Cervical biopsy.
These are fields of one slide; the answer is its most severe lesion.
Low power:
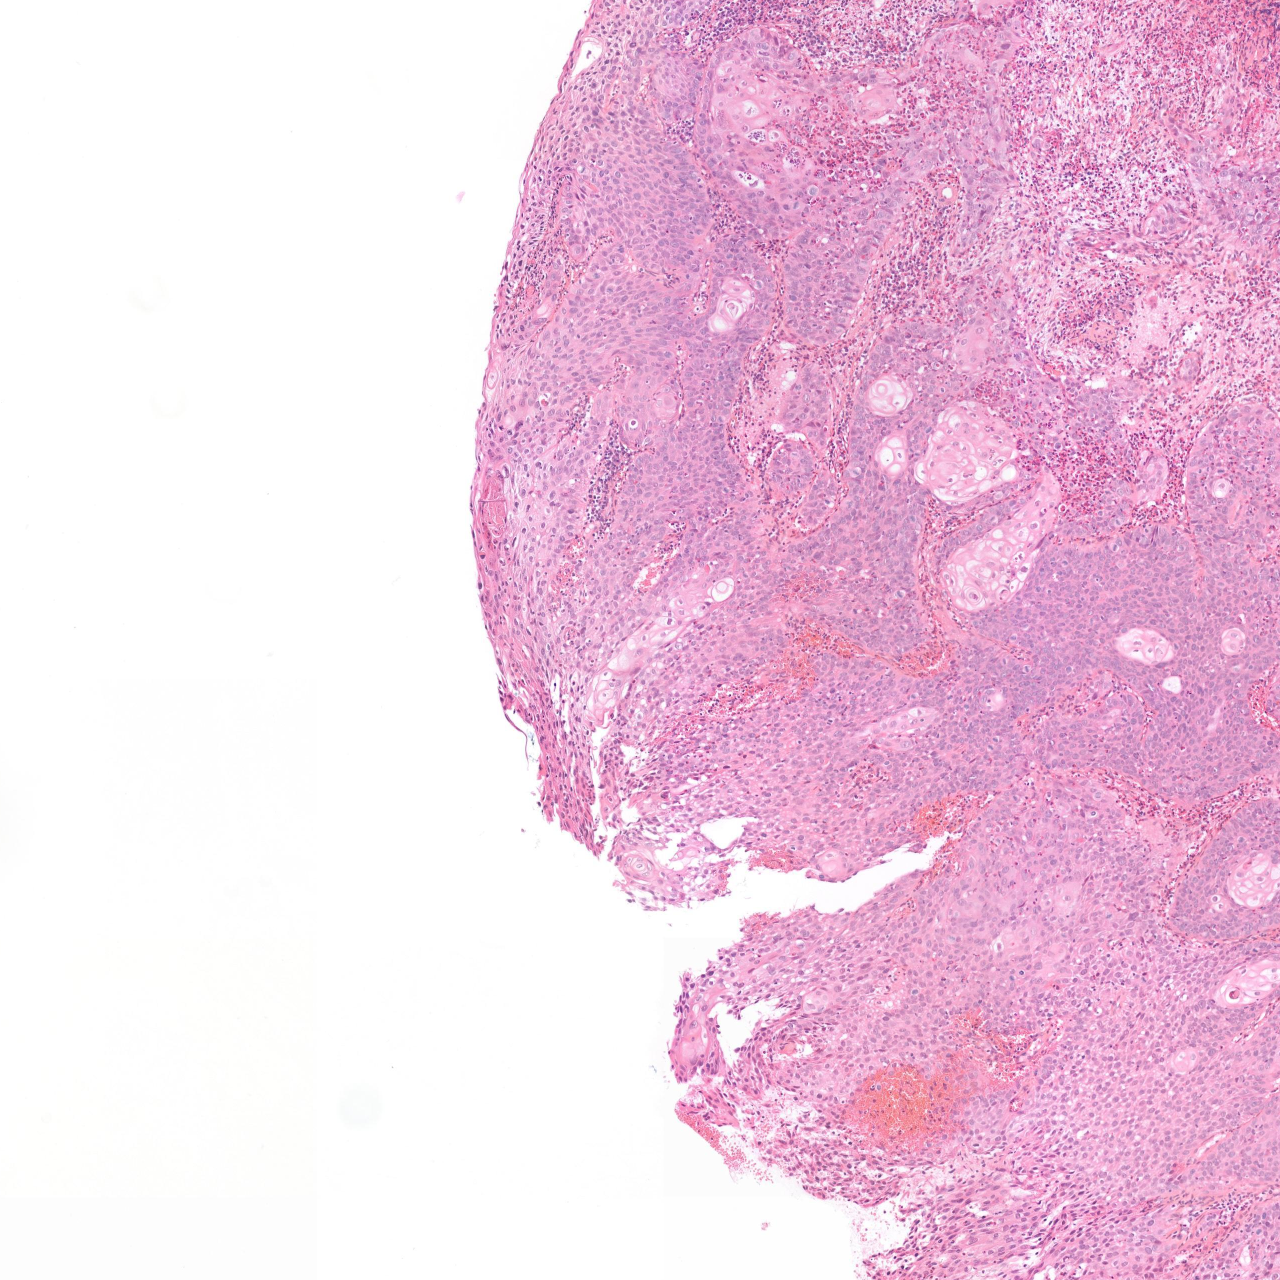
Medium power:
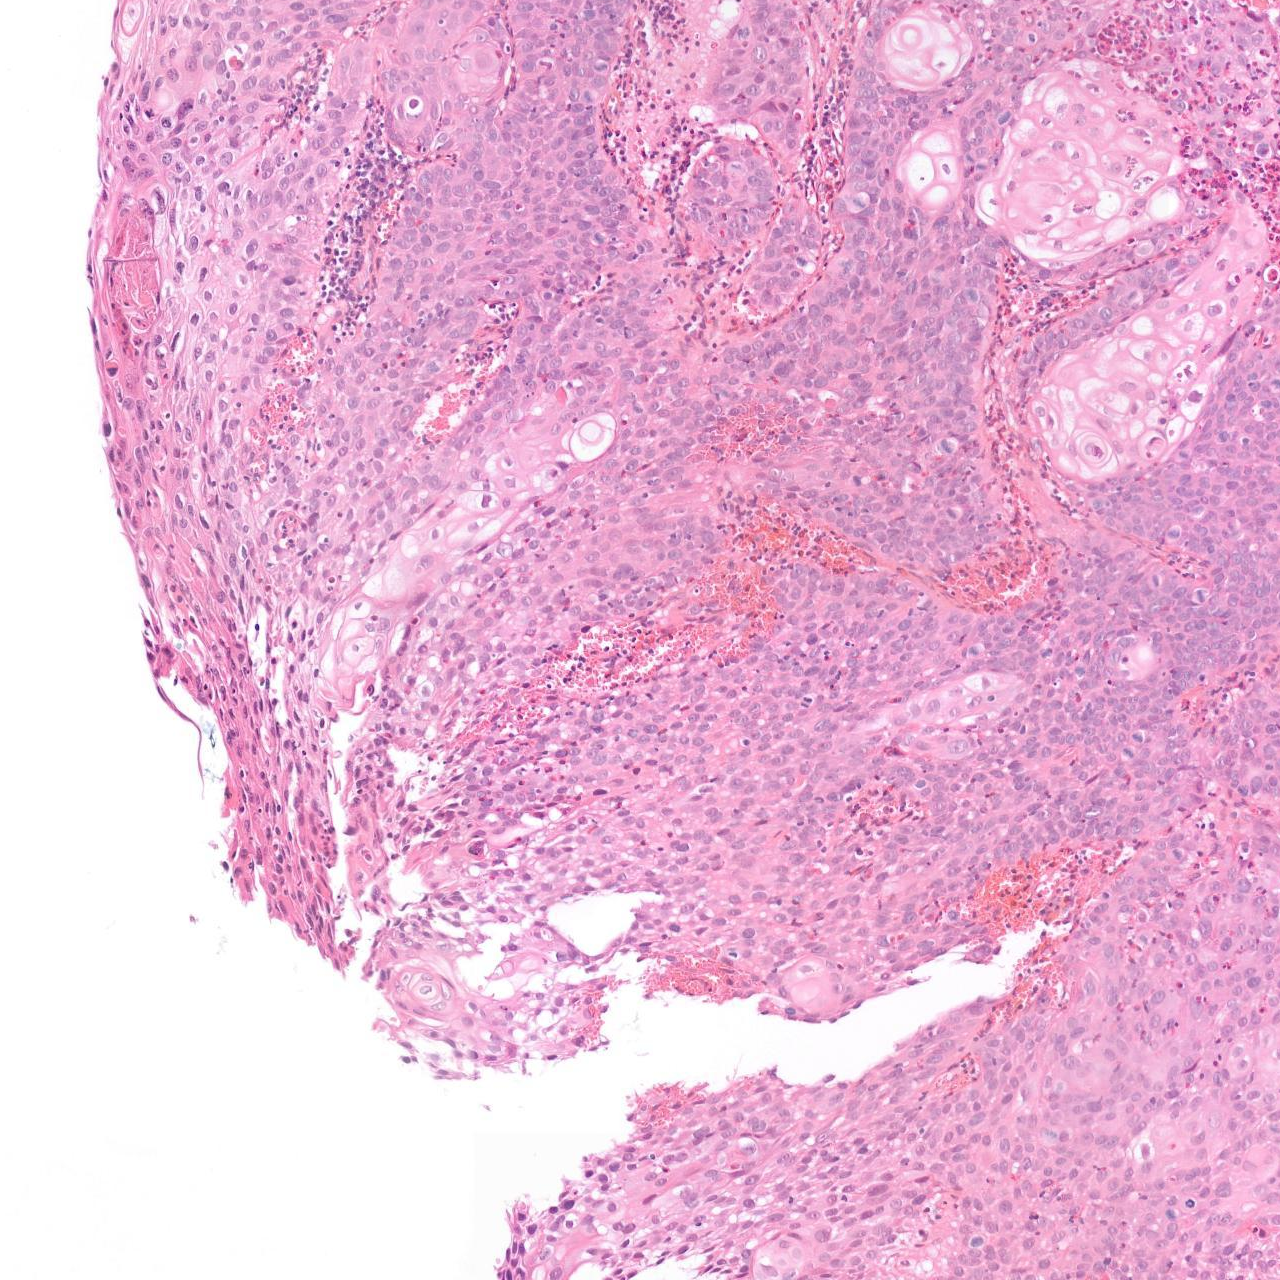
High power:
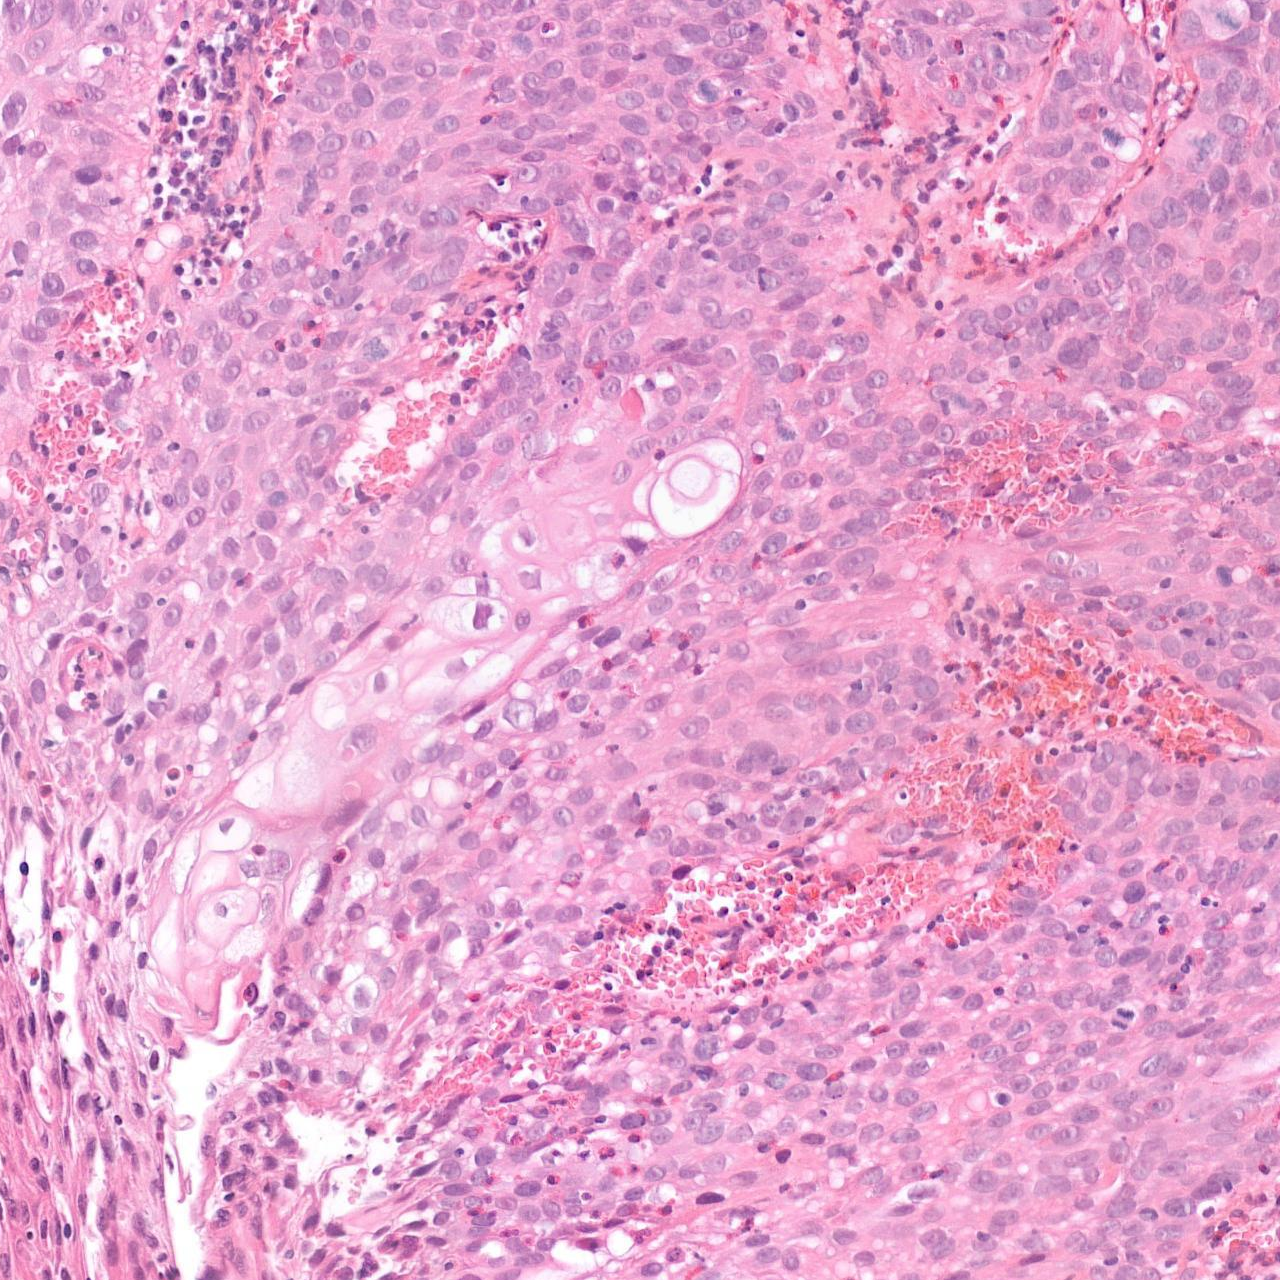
Slide grade: invasive squamous carcinoma.